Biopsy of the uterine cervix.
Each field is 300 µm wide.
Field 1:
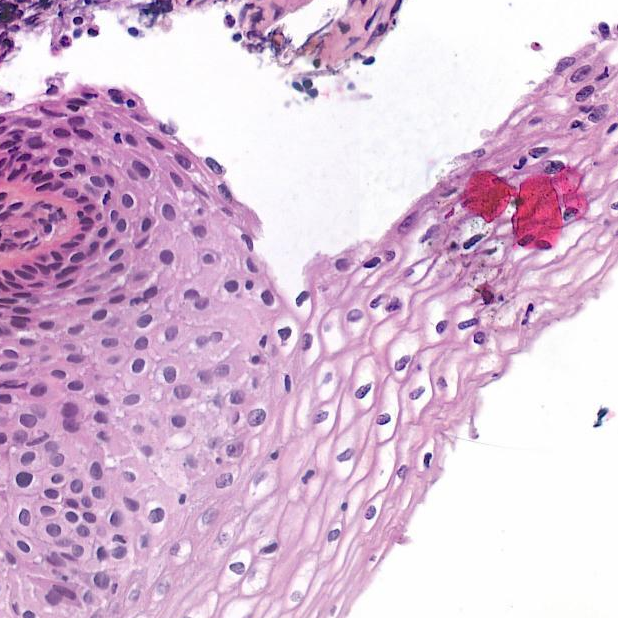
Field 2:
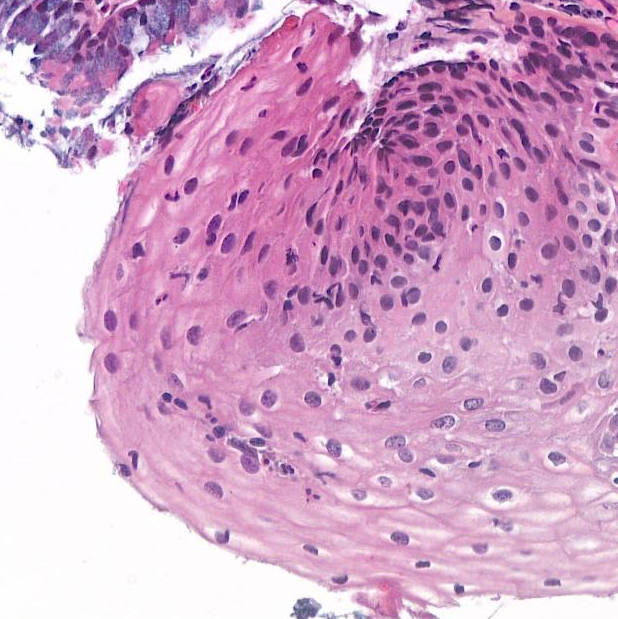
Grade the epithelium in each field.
Field 1: benign.
Field 2: benign.